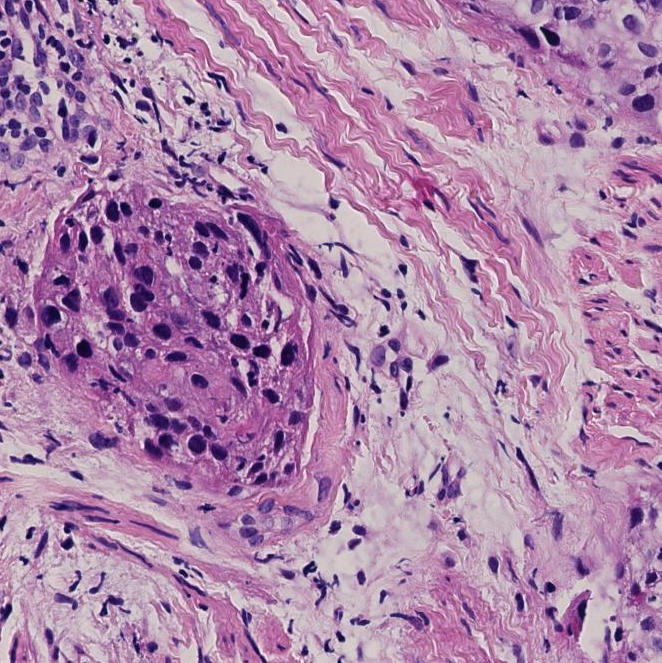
Cervical biopsy.
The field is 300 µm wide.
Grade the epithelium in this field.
Invasive cancer (squamous carcinoma).